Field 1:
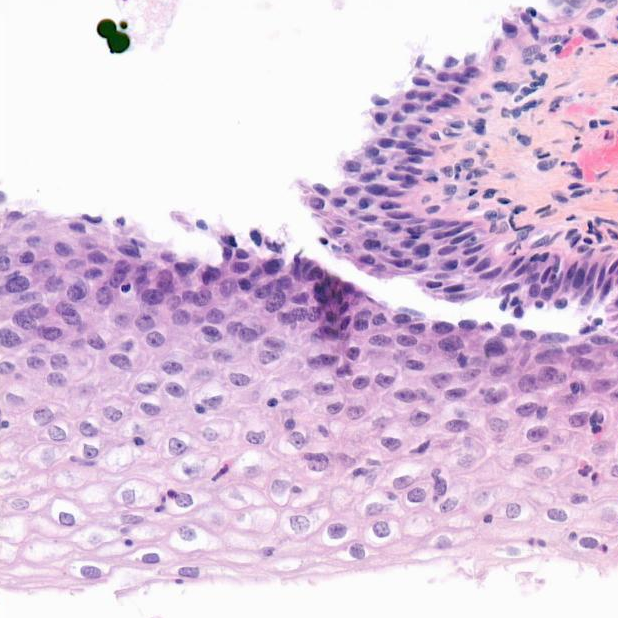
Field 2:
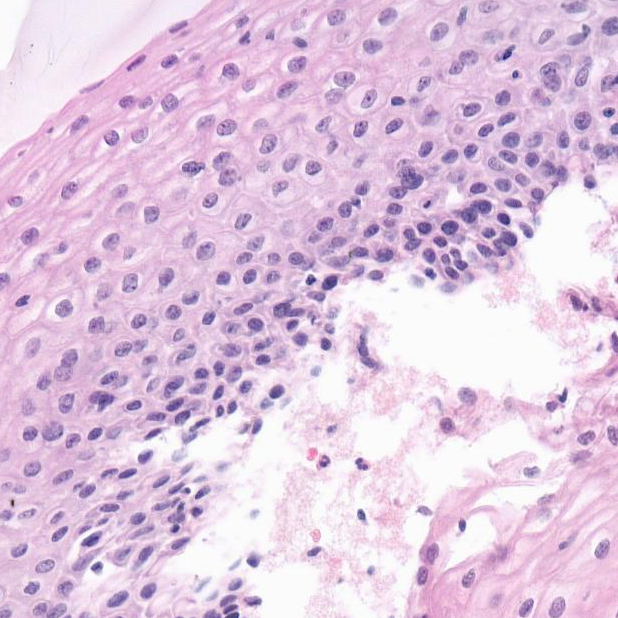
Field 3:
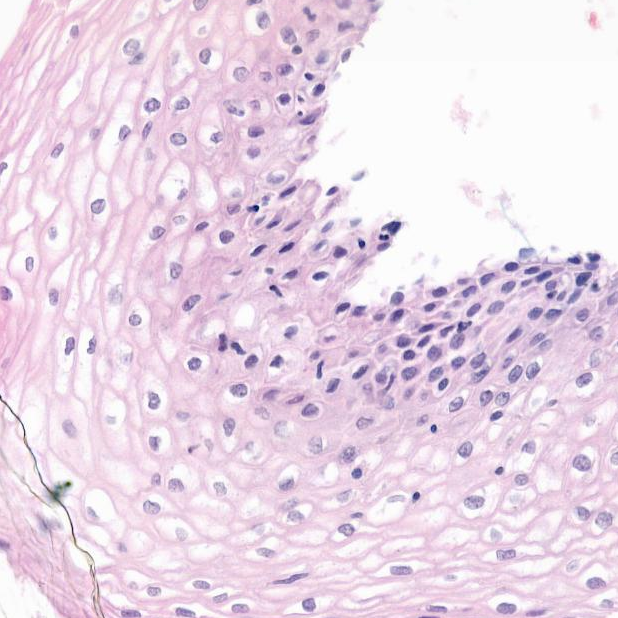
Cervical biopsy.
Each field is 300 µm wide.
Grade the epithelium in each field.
Field 1: benign (normal or subnormal).
Field 2: benign (normal or subnormal).
Field 3: benign (normal or subnormal).